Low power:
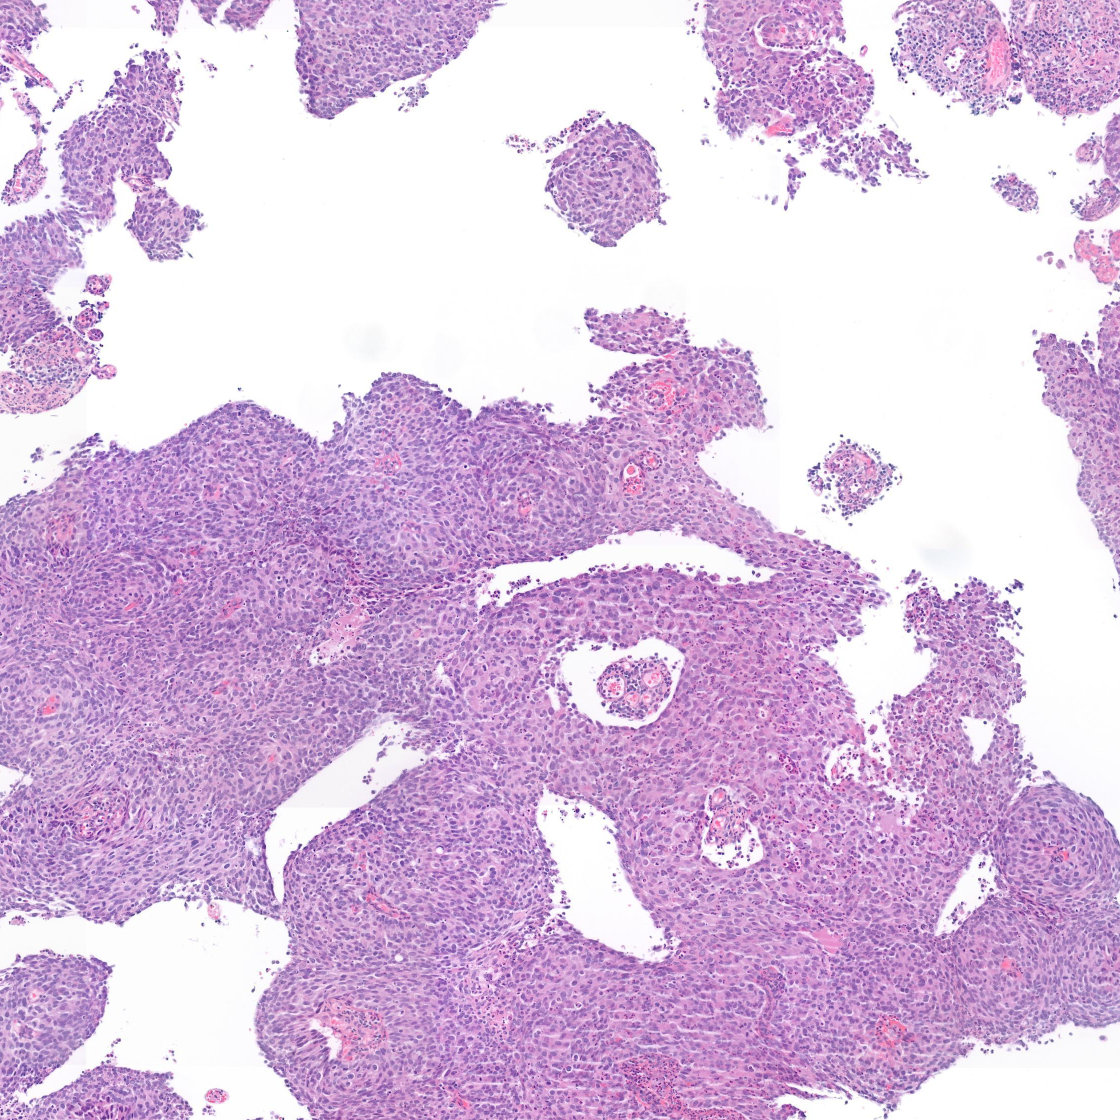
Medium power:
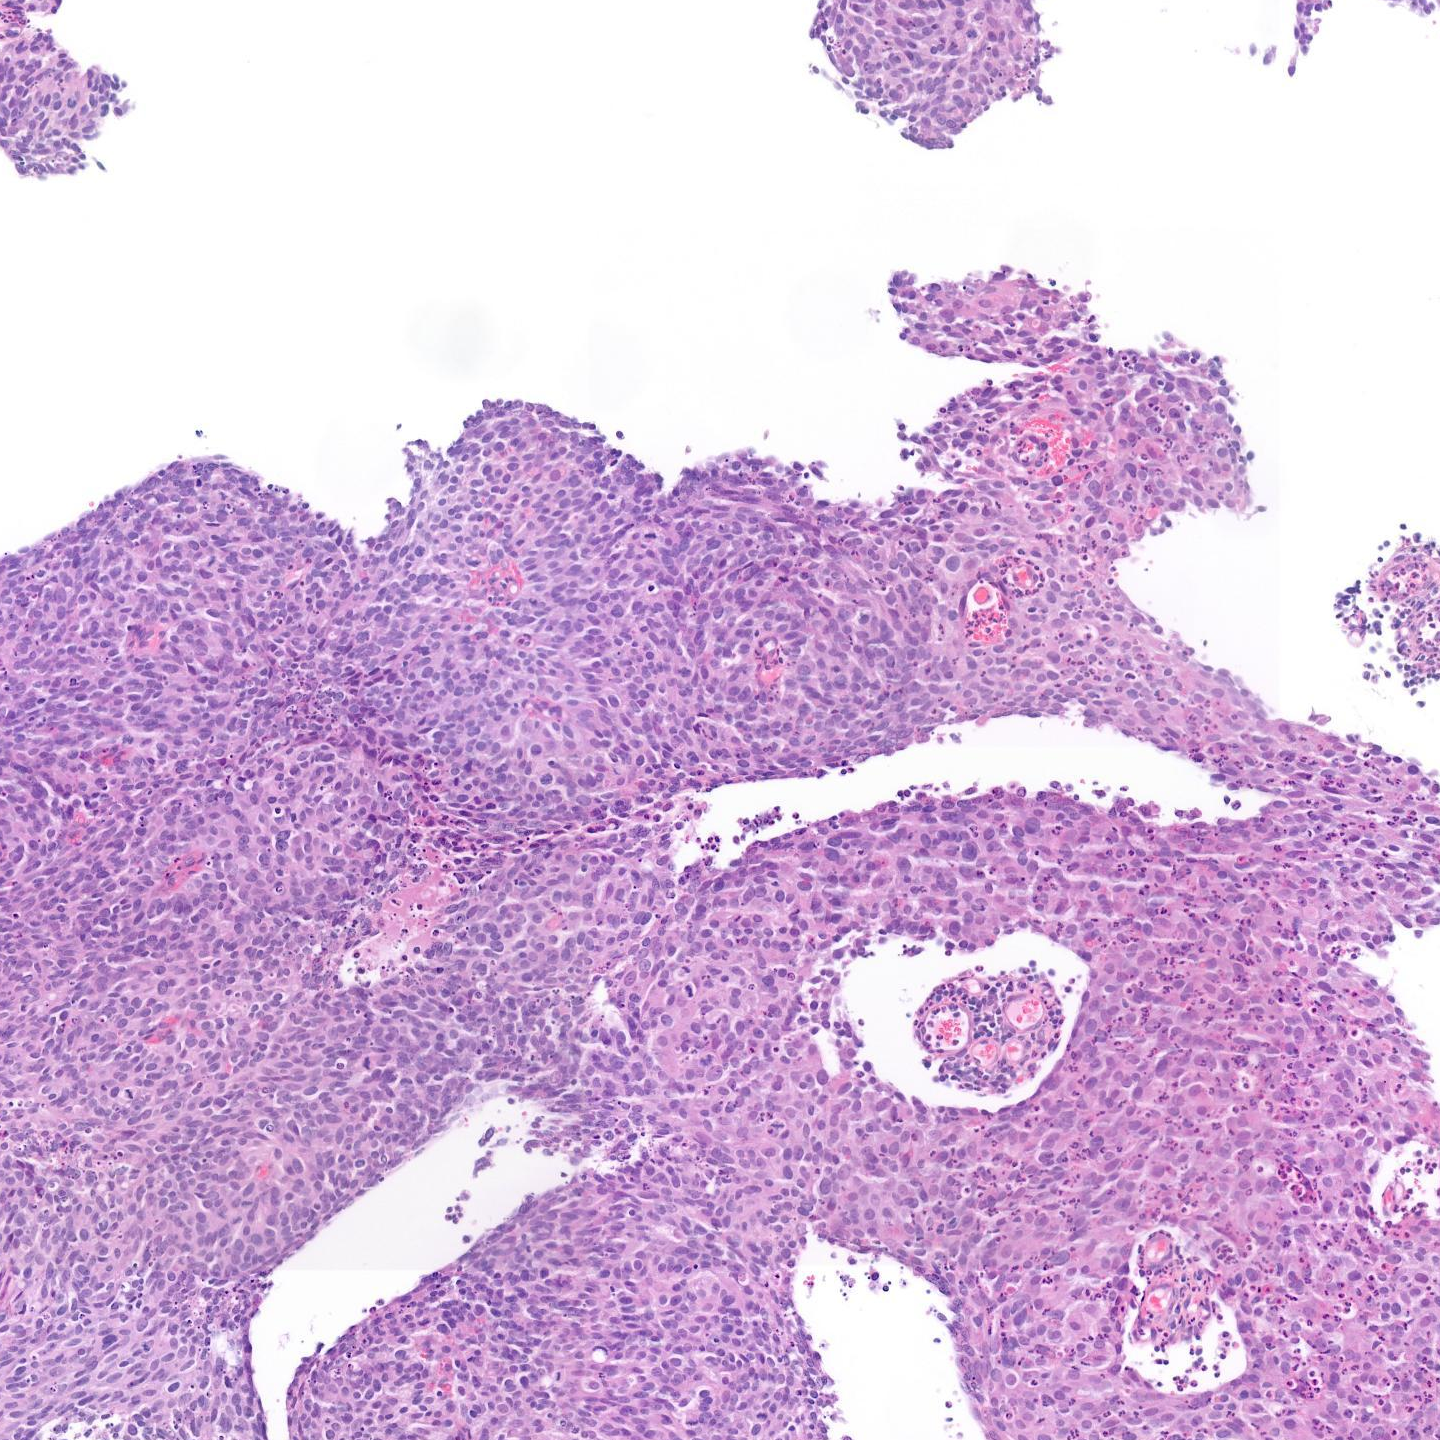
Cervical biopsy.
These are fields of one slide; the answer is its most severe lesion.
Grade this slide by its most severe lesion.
Most severe finding on the slide: invasive cancer (squamous carcinoma).